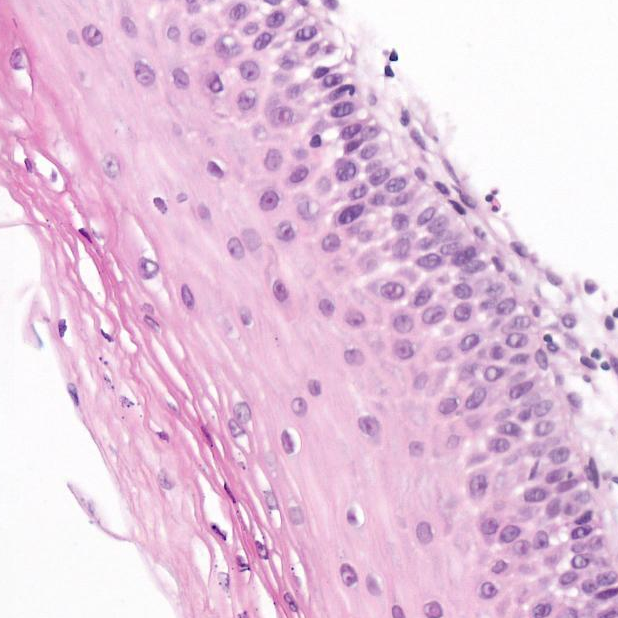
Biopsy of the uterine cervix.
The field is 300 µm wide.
Benign.